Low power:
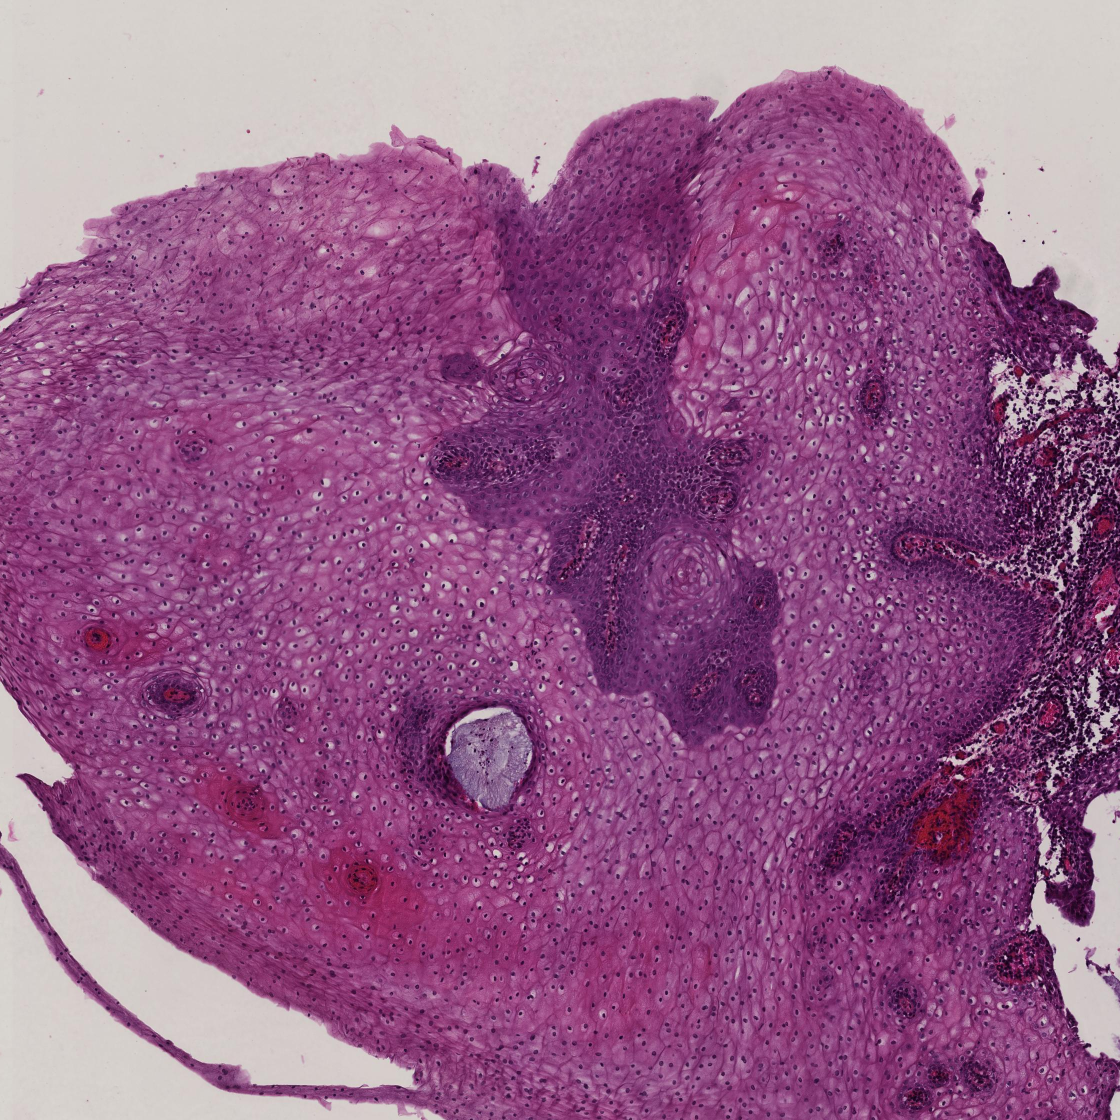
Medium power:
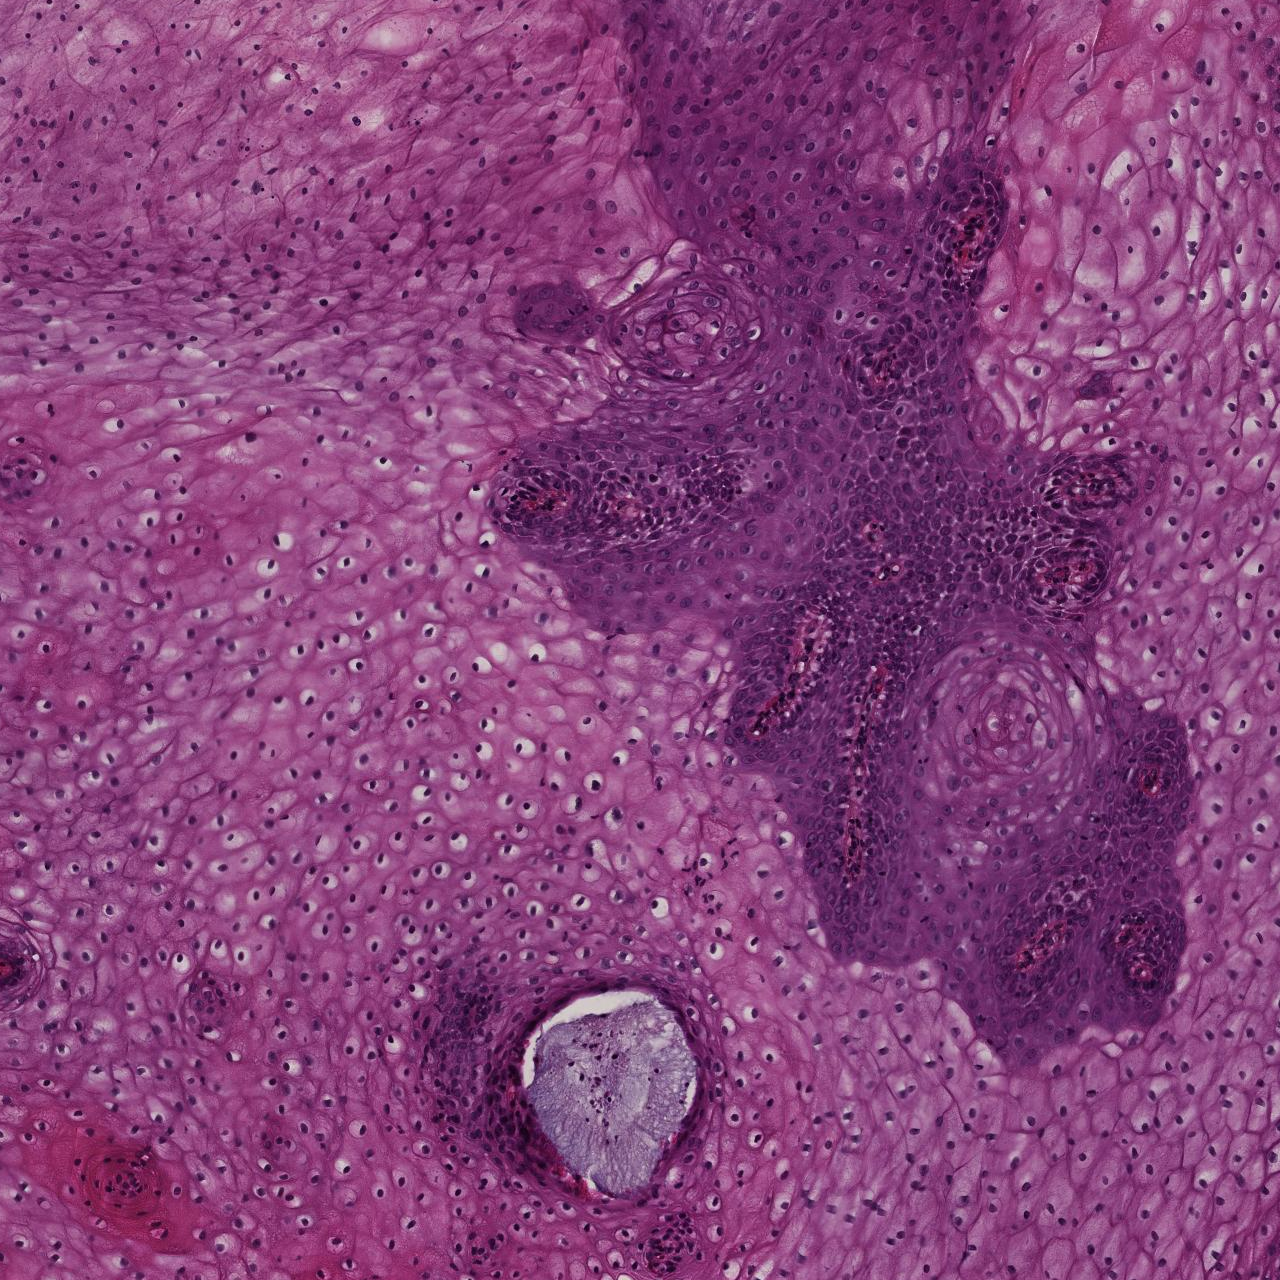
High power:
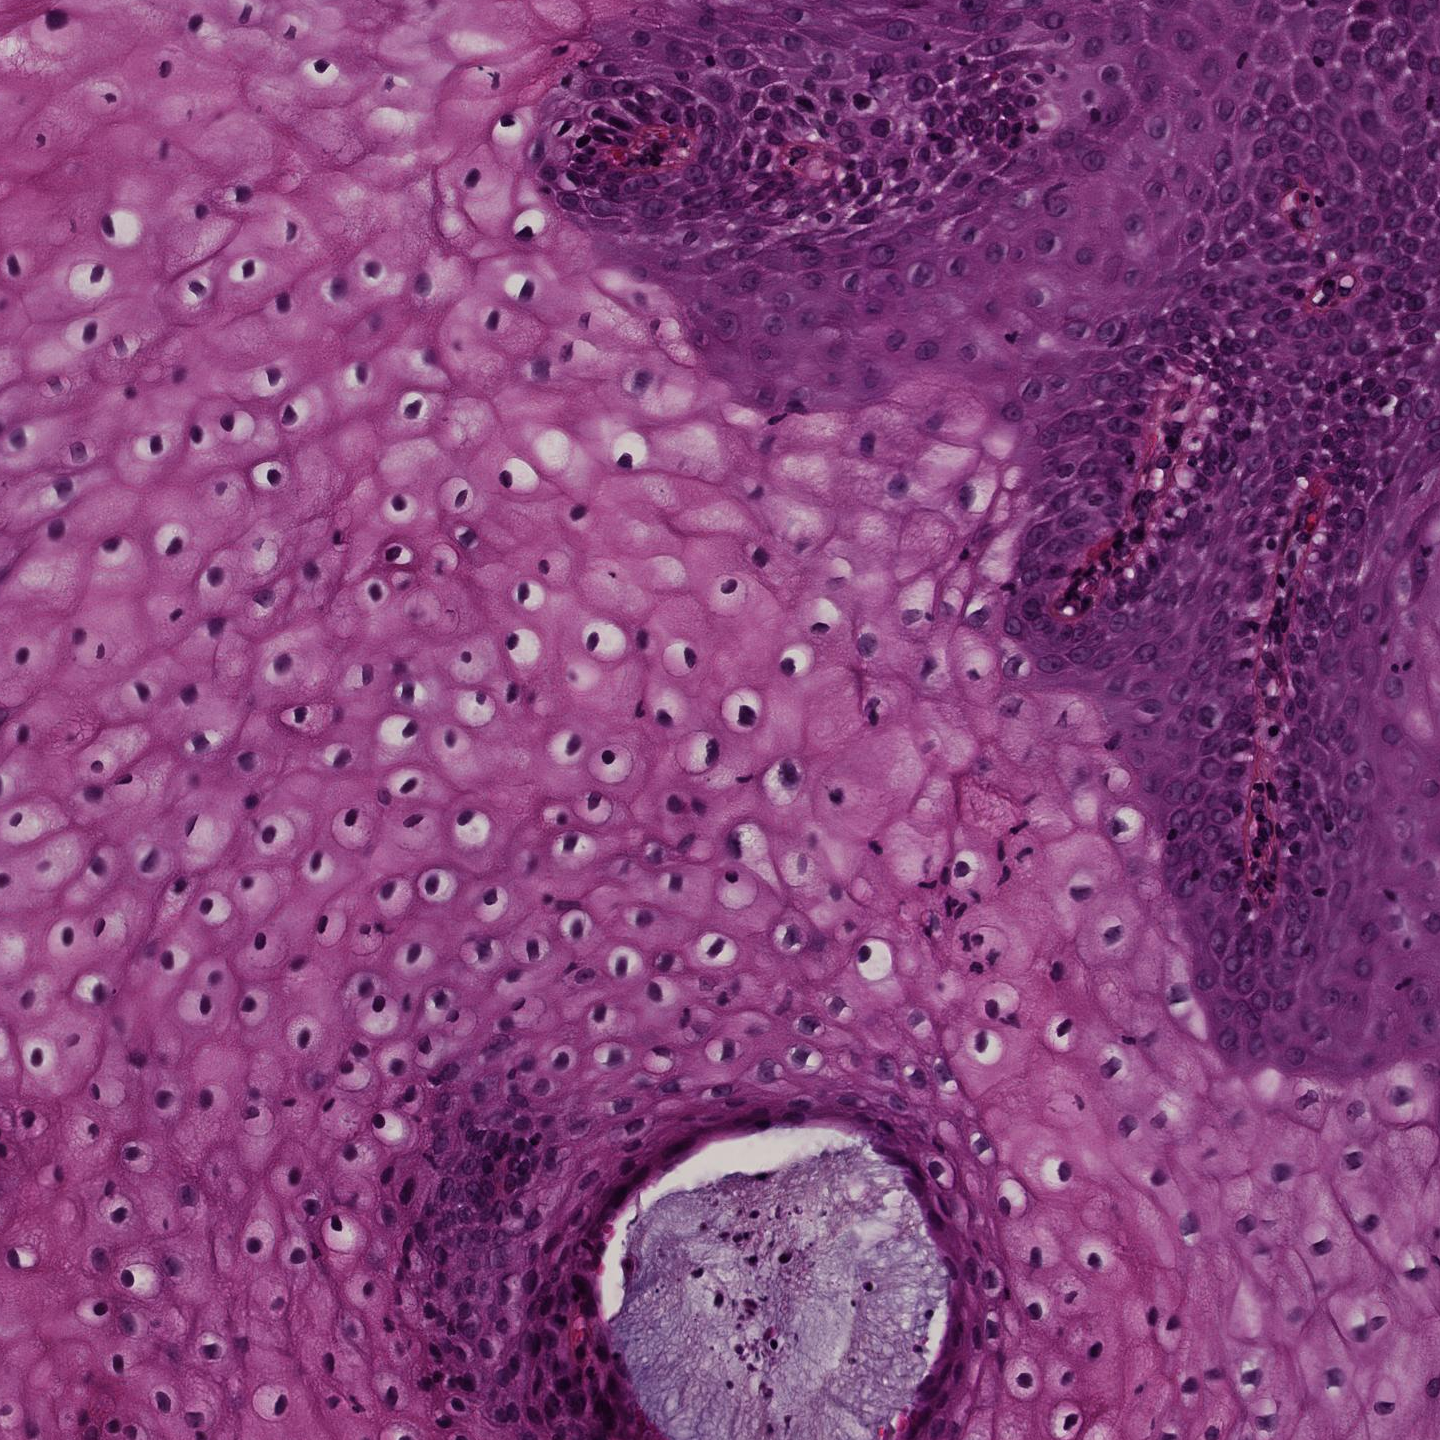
Biopsy of the uterine cervix.
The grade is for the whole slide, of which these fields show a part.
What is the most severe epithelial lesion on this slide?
Slide grade: benign.